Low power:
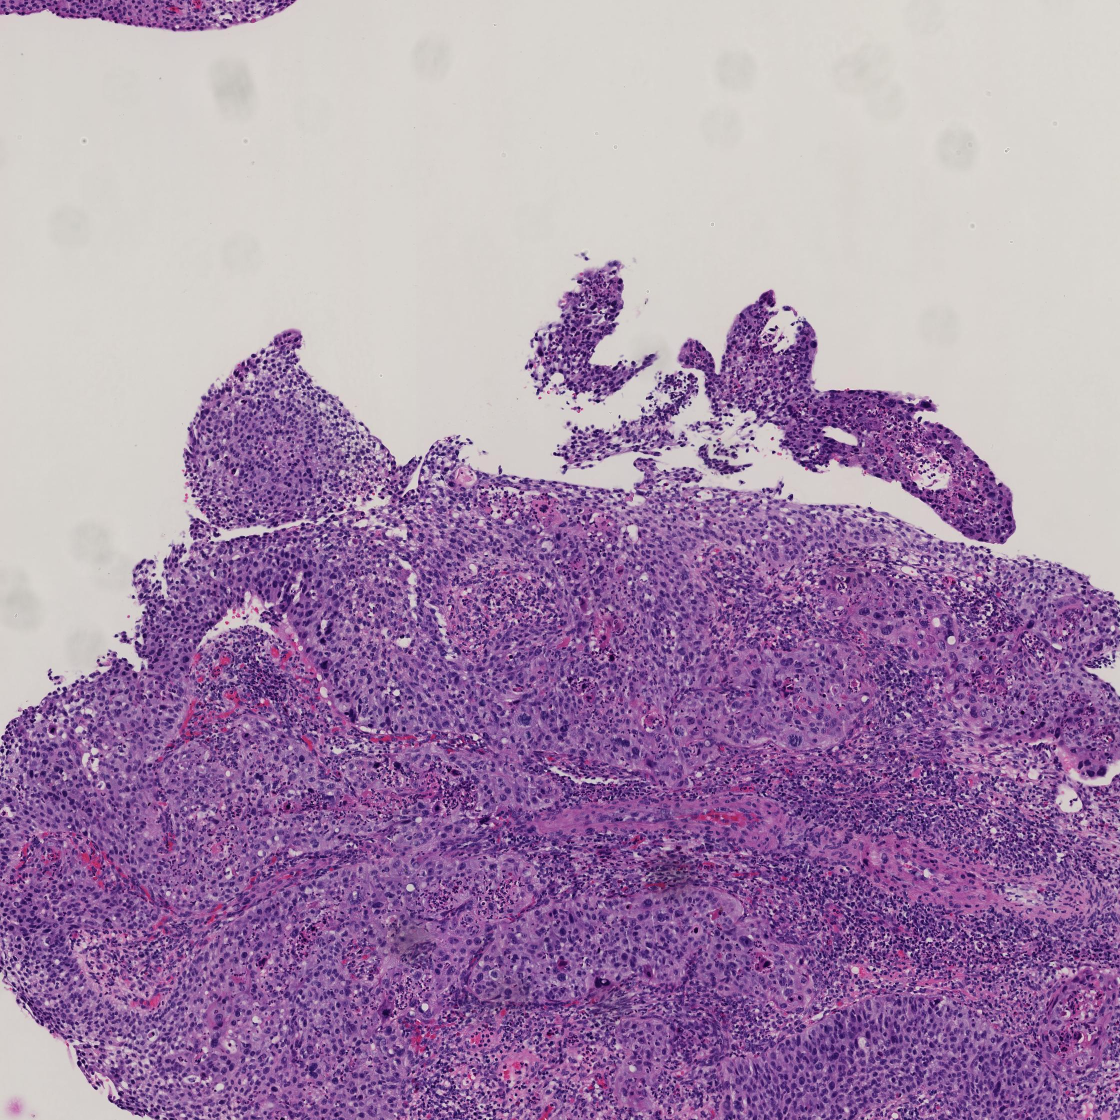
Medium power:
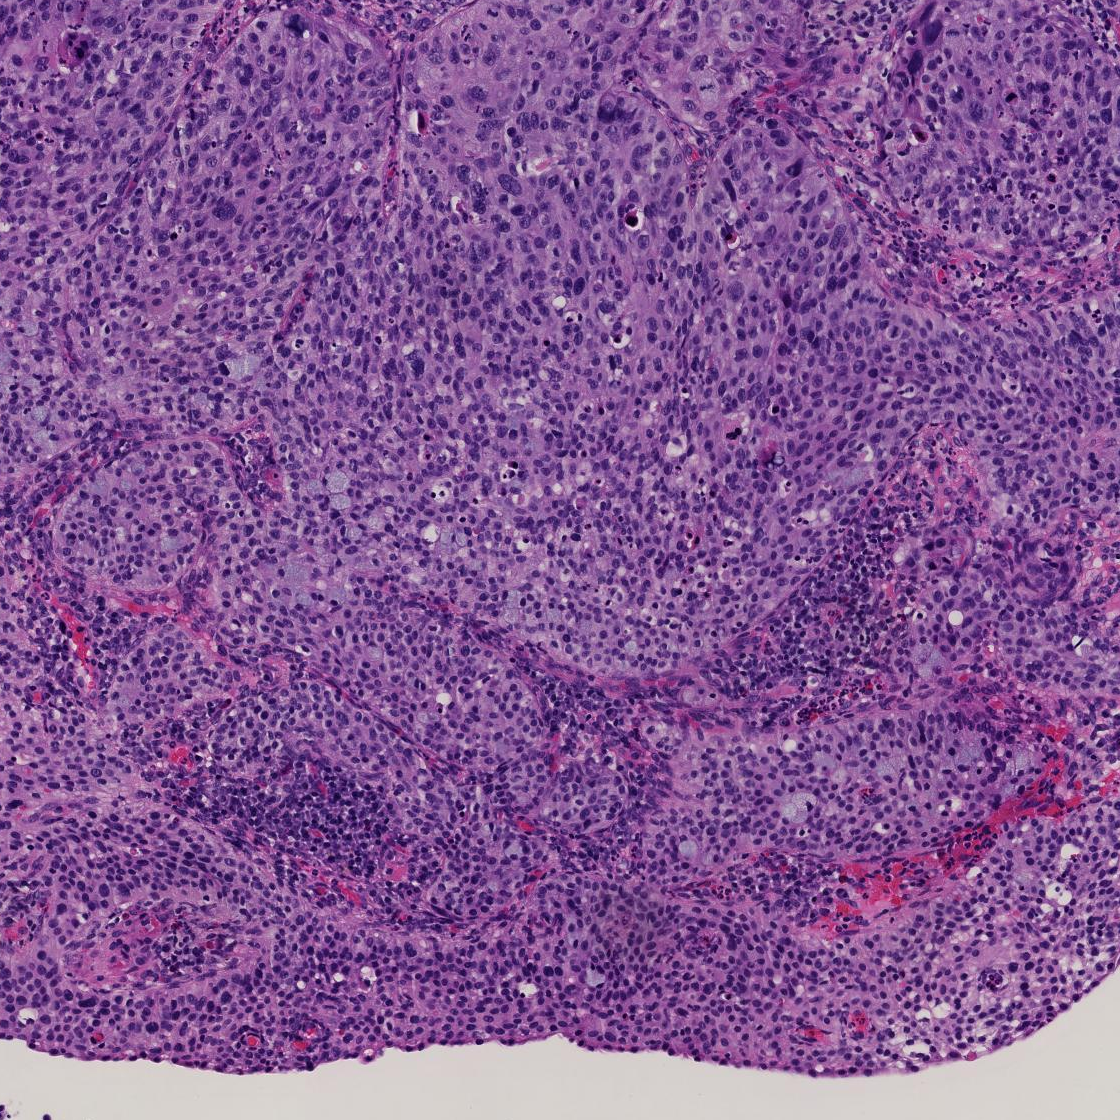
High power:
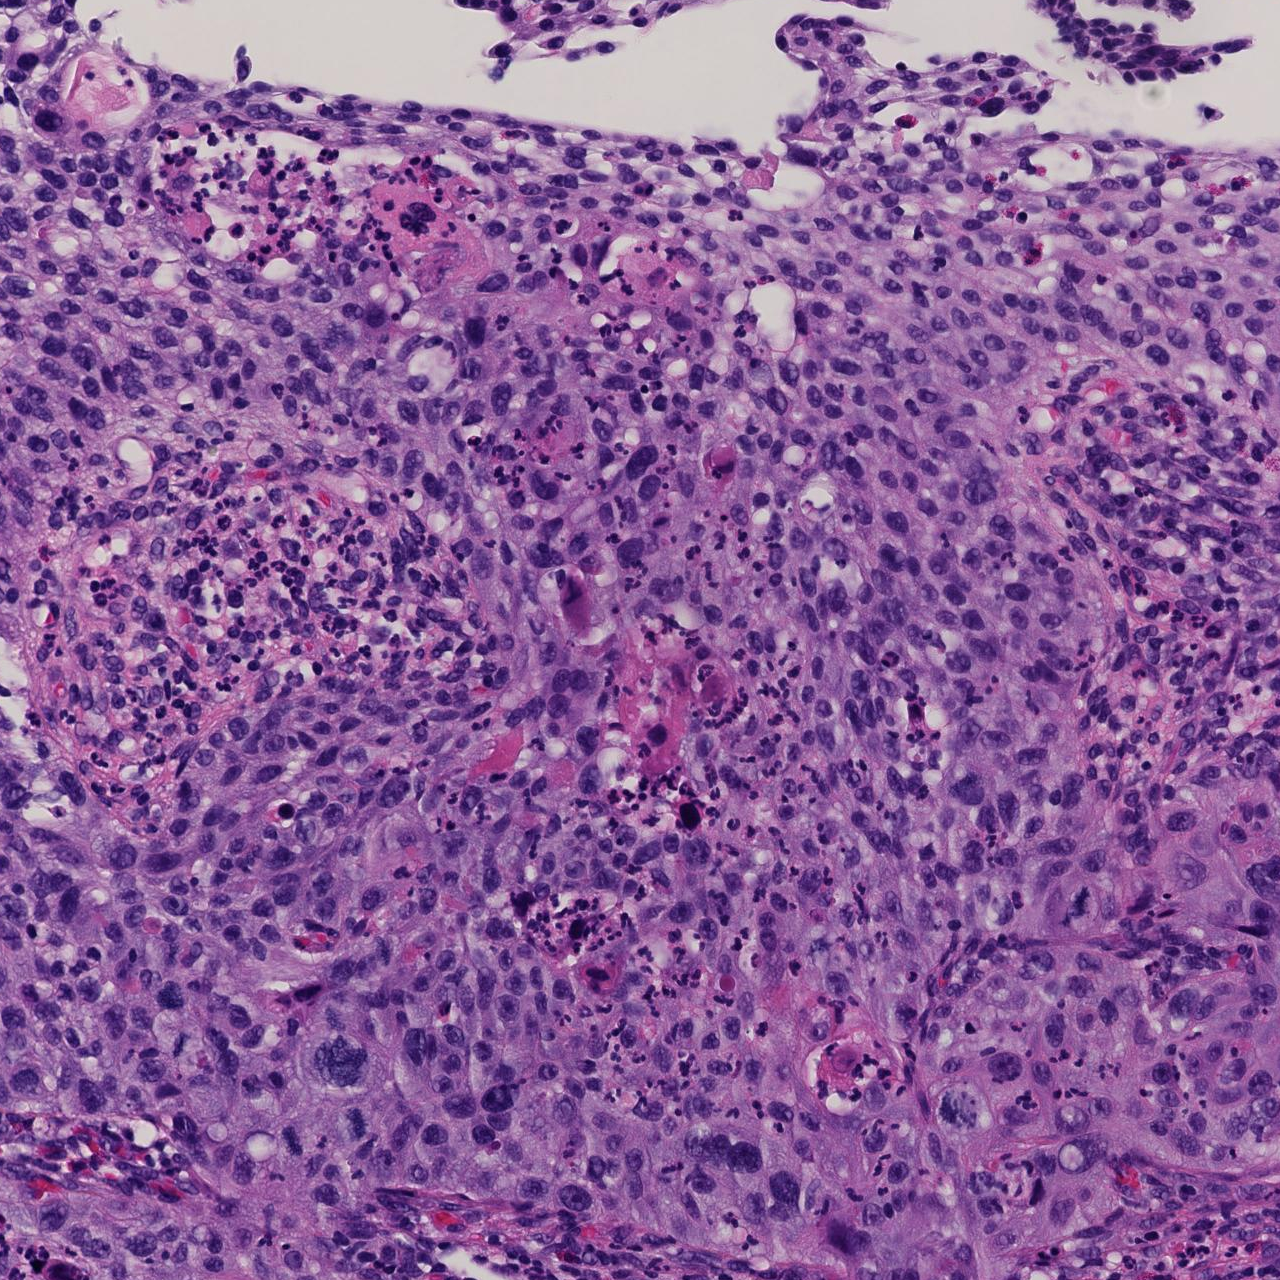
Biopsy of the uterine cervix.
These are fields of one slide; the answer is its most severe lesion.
Invasive cancer (squamous carcinoma).